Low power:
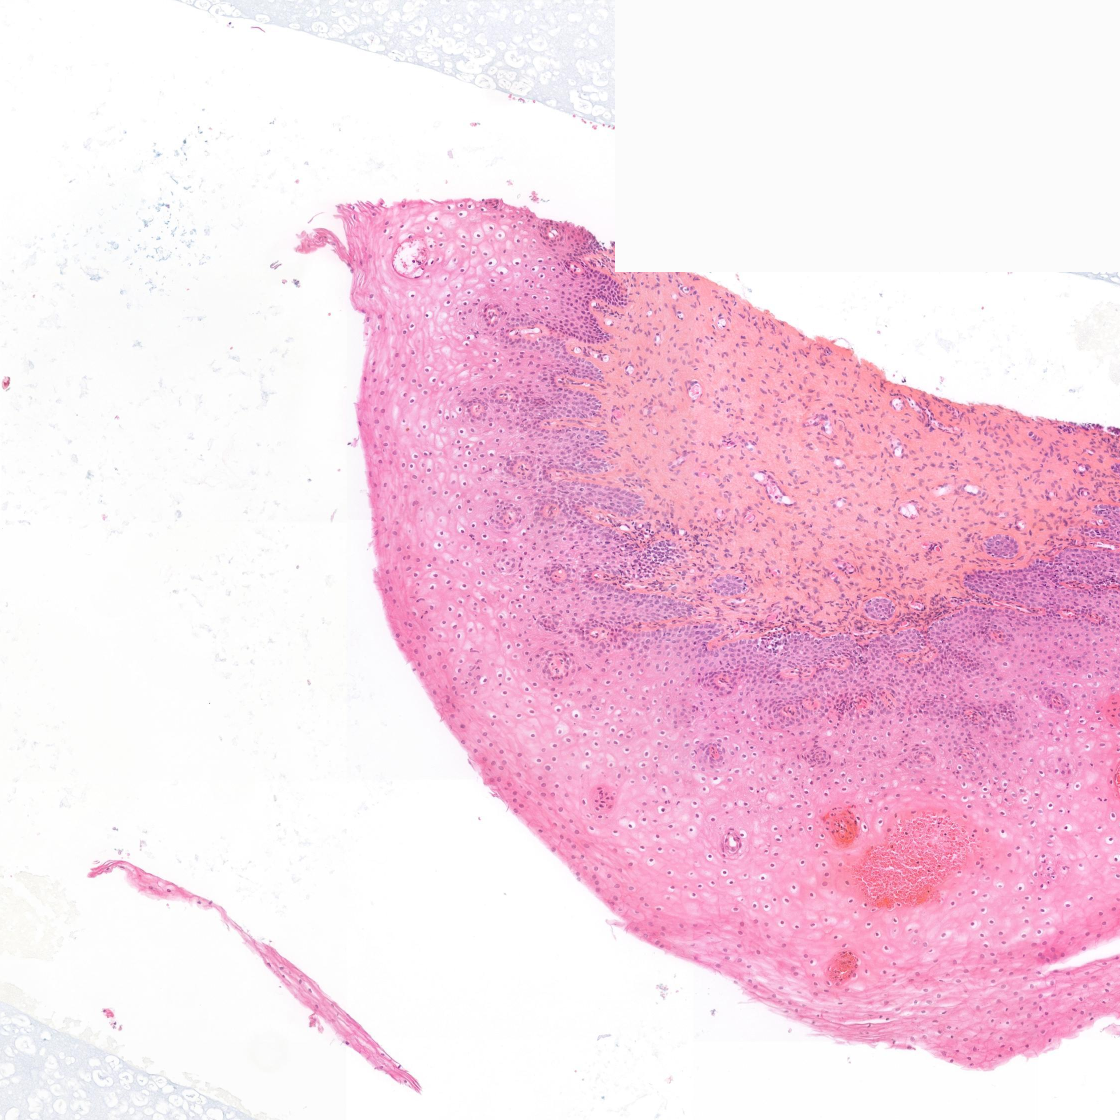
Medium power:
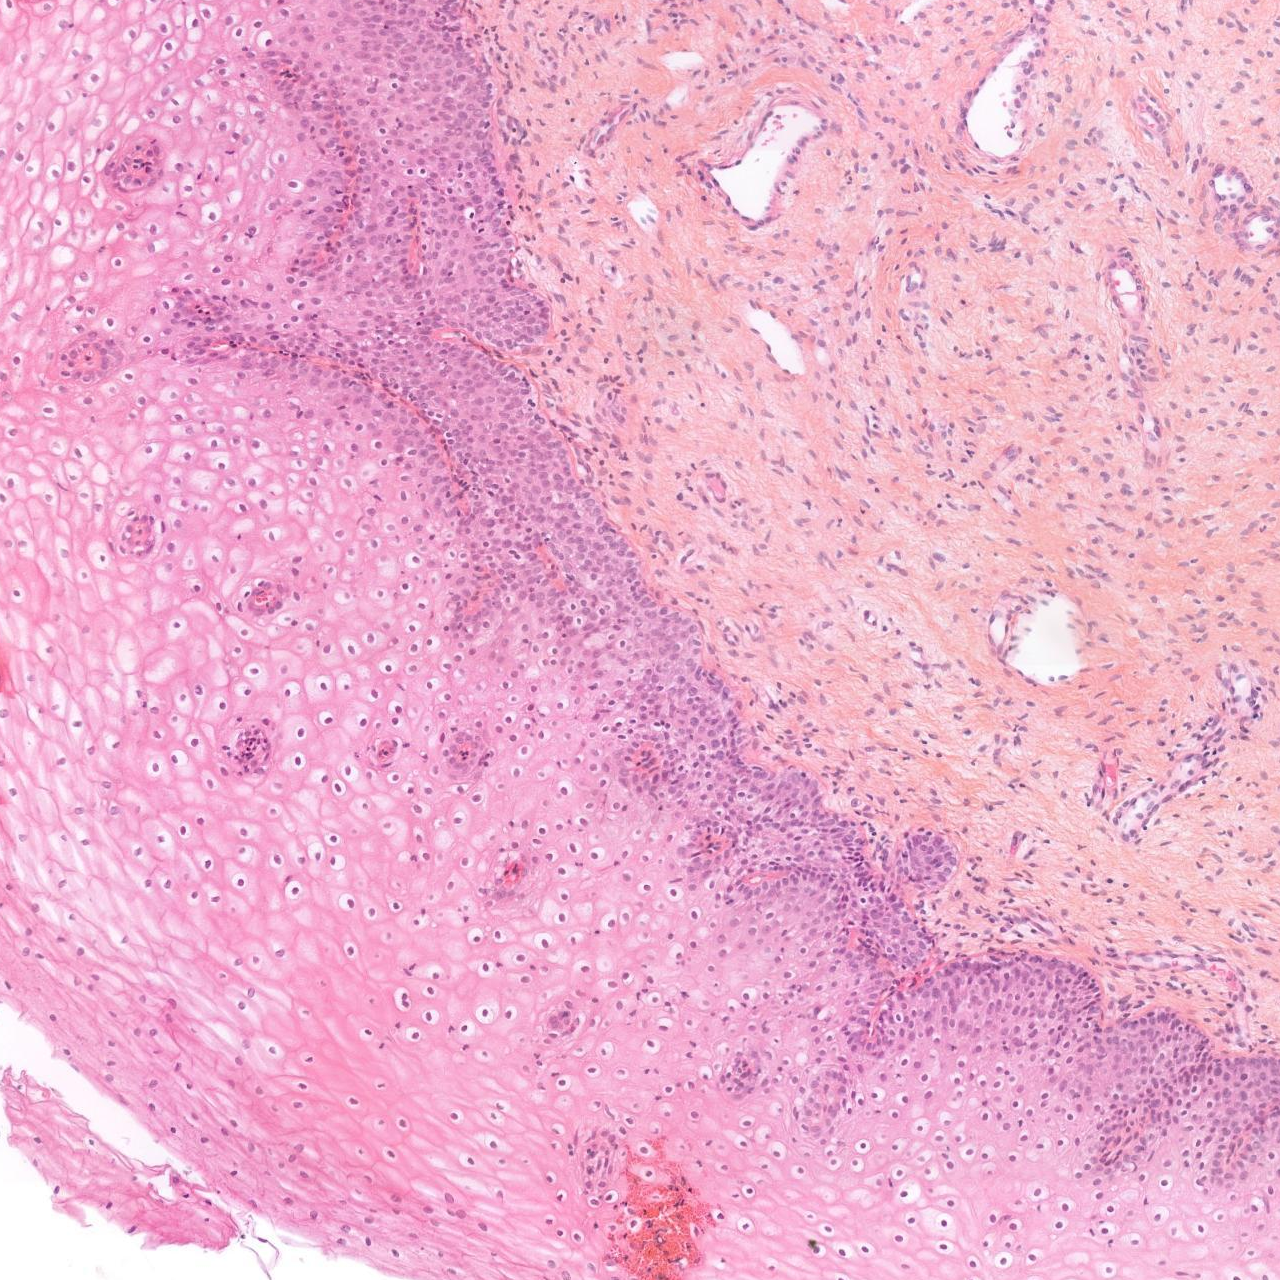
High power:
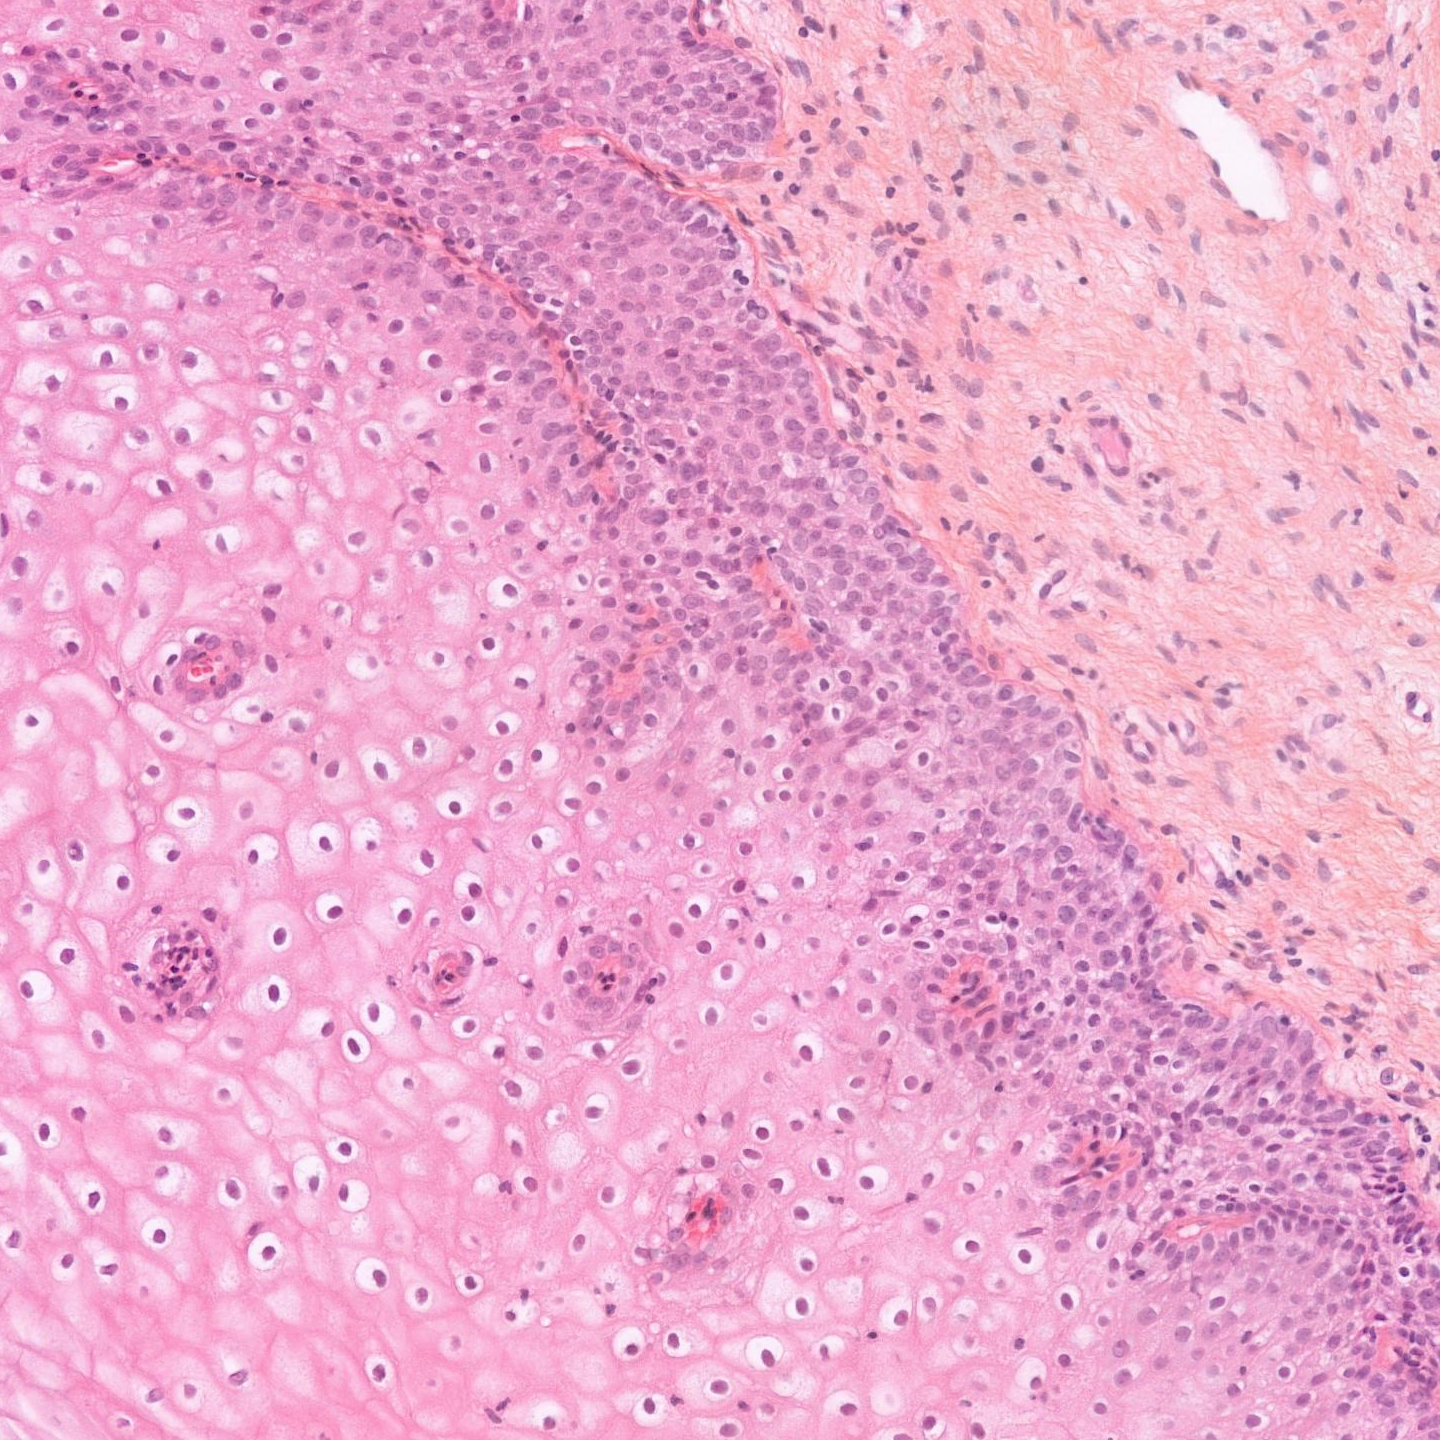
Cervical biopsy.
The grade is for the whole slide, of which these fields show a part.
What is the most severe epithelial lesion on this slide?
Benign (normal or subnormal).